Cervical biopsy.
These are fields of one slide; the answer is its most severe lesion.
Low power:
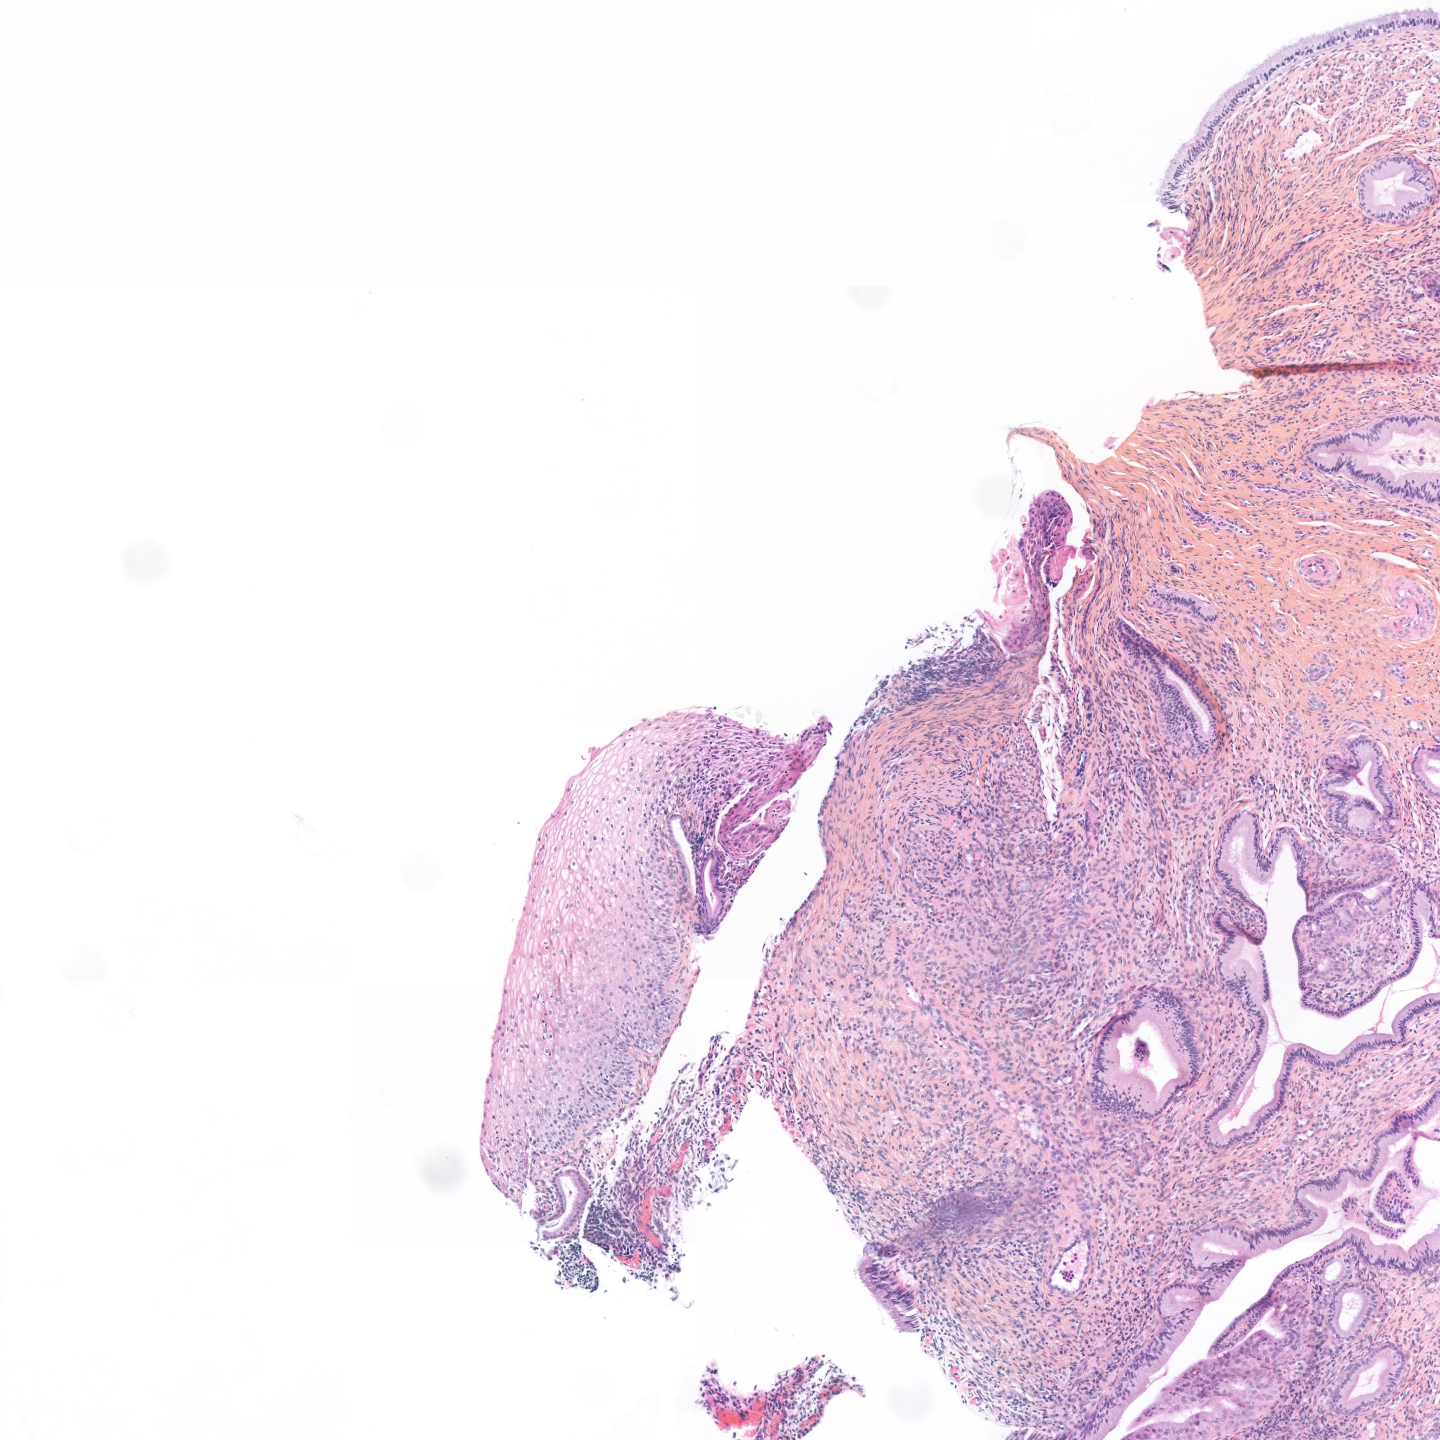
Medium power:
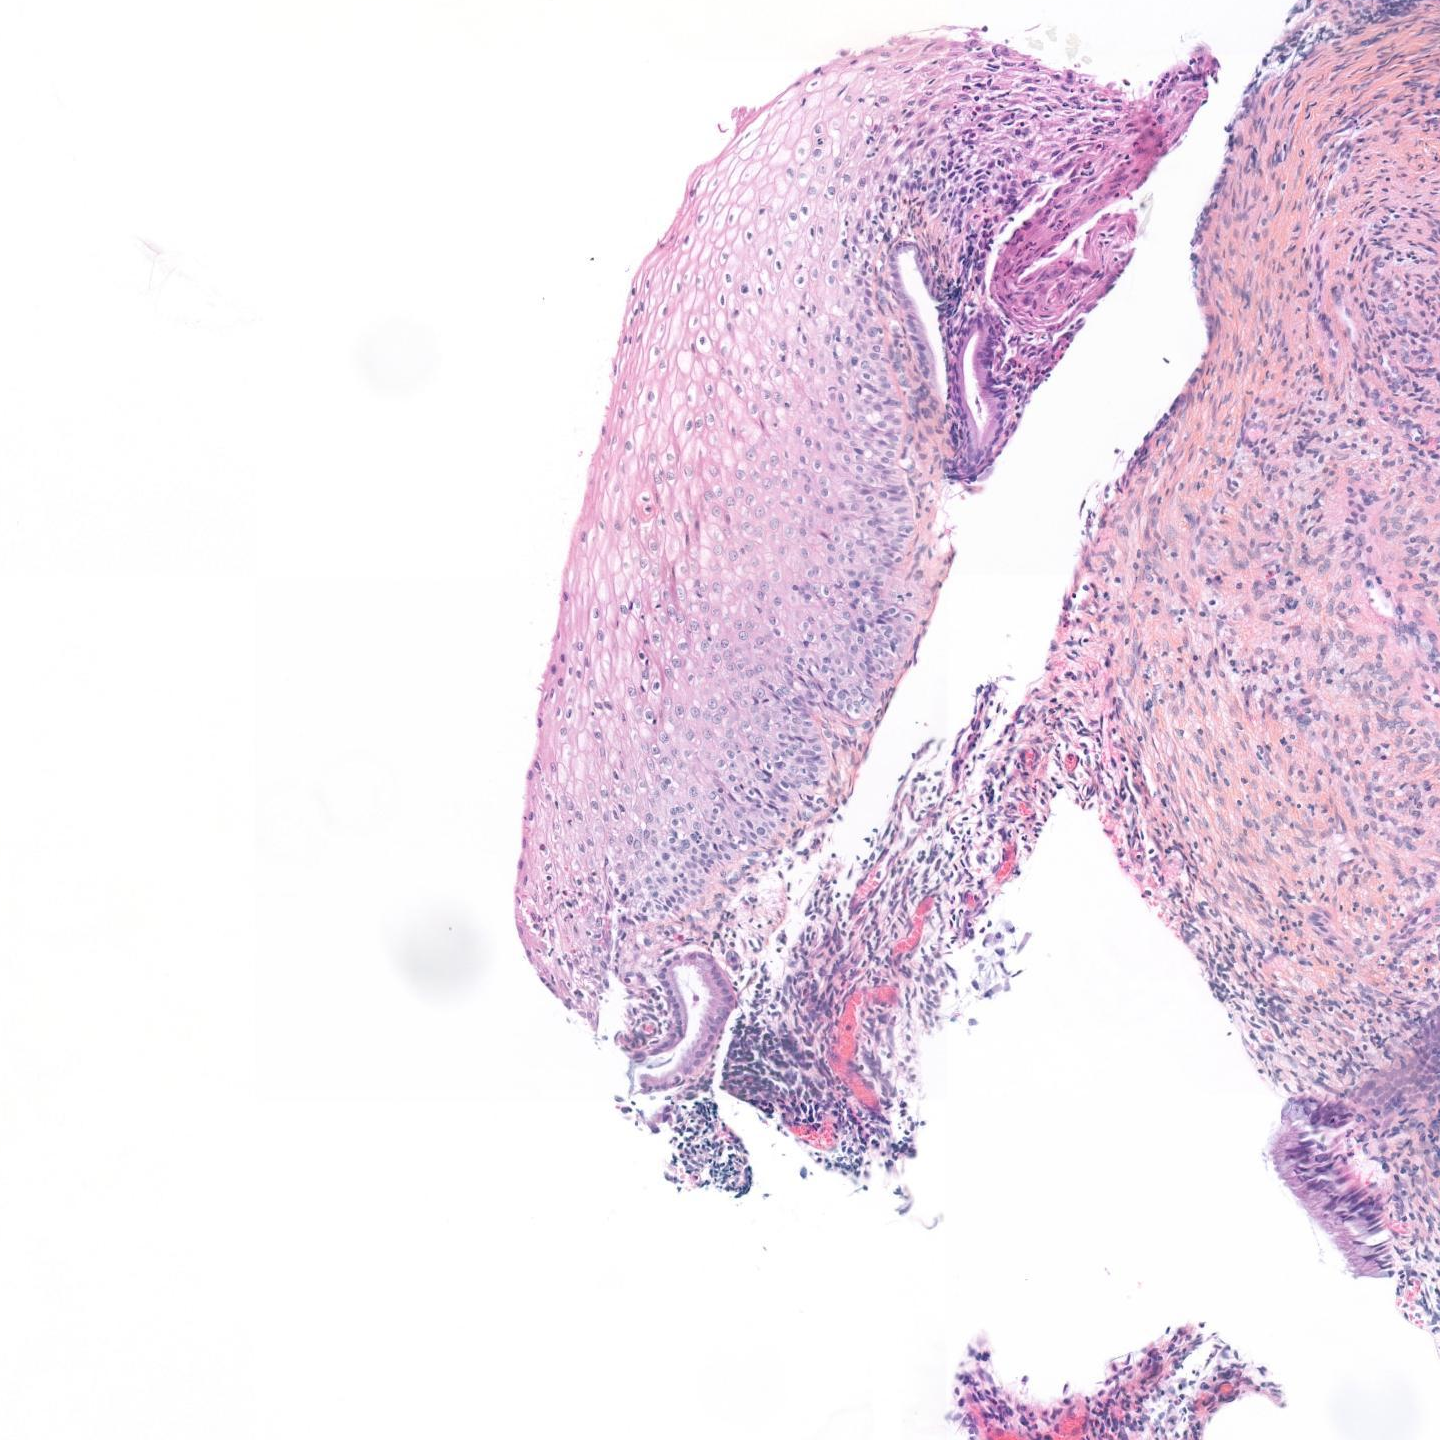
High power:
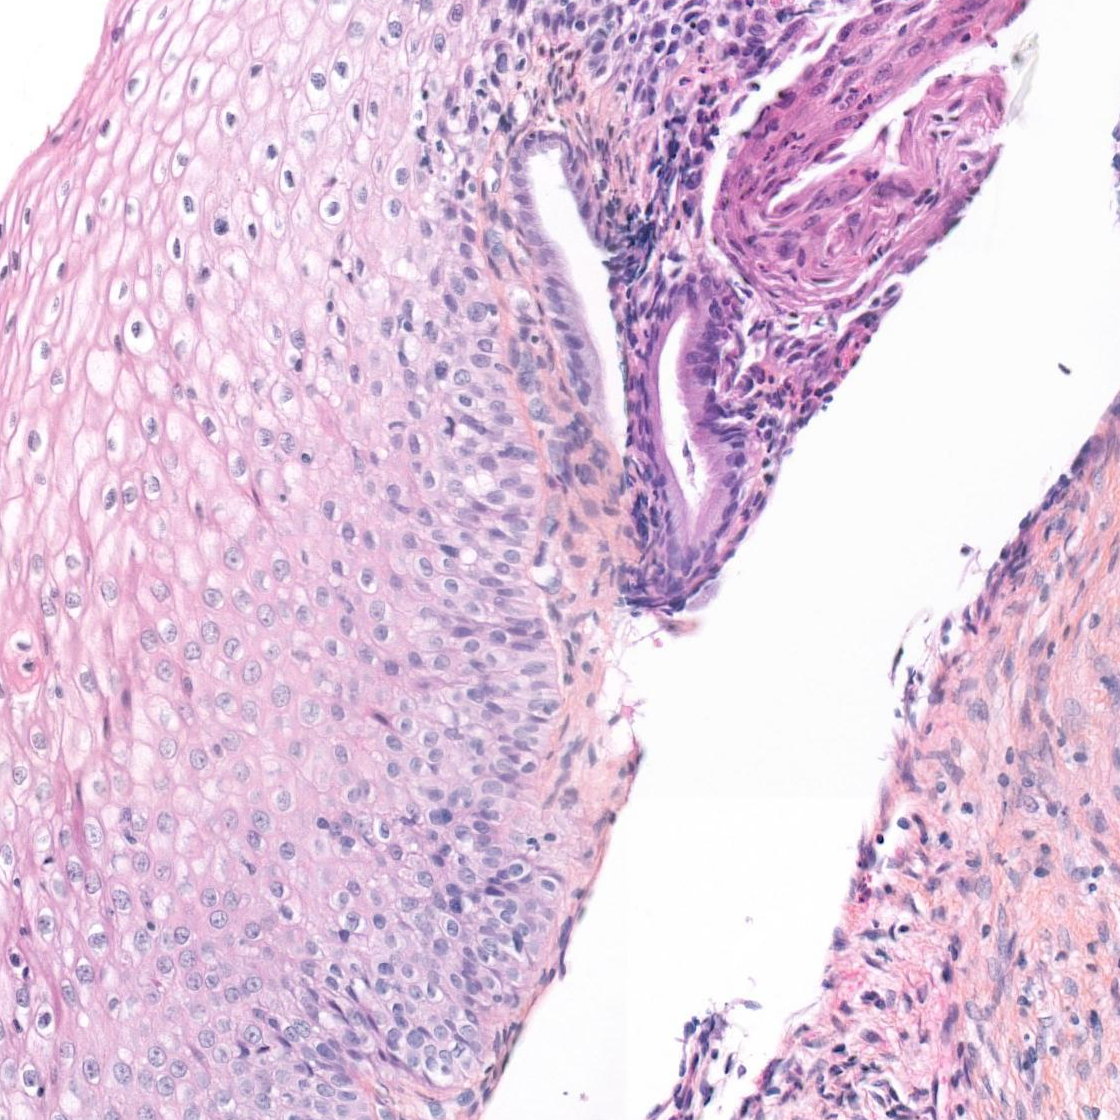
LSIL (low-grade squamous intraepithelial lesion).